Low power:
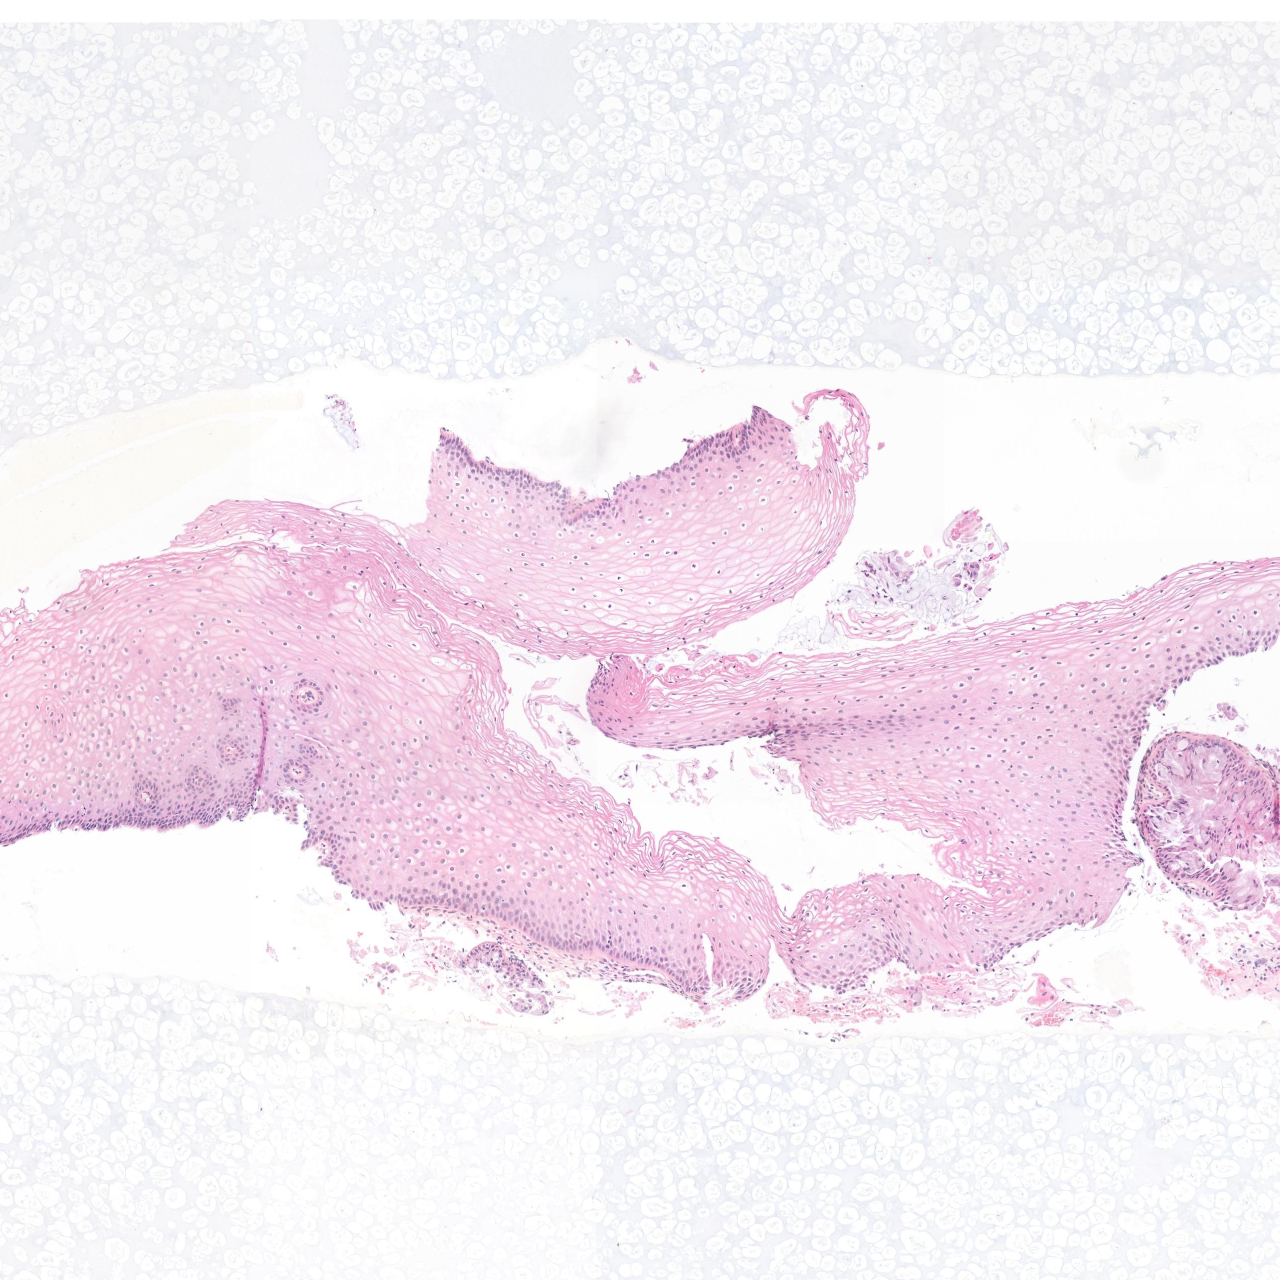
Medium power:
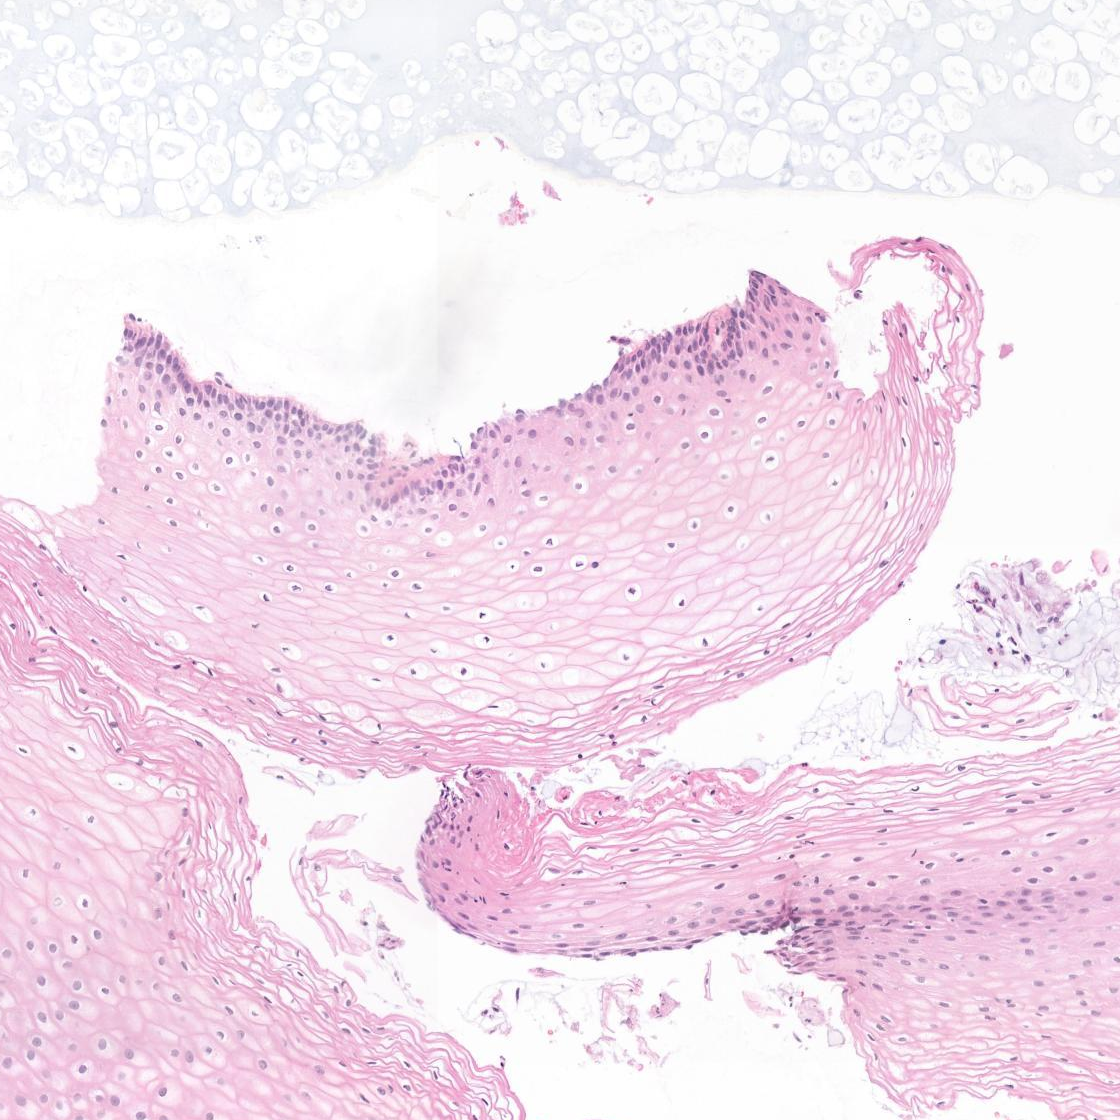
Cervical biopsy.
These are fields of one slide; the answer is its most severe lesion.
Most severe finding on the slide: benign.